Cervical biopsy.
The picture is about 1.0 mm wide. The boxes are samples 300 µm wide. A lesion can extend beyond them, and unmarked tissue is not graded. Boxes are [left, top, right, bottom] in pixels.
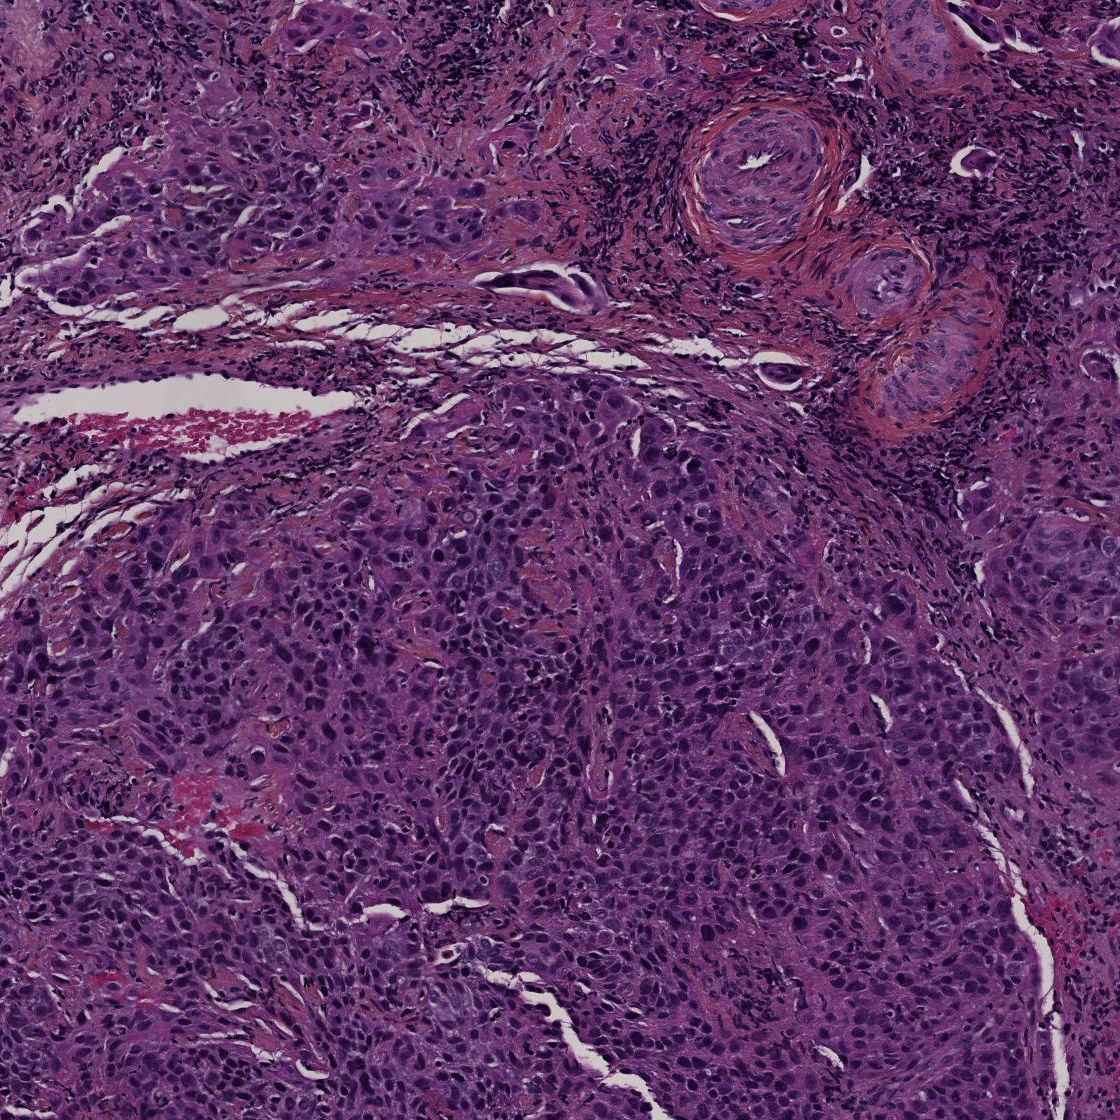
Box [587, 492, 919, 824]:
Invasive squamous carcinoma.